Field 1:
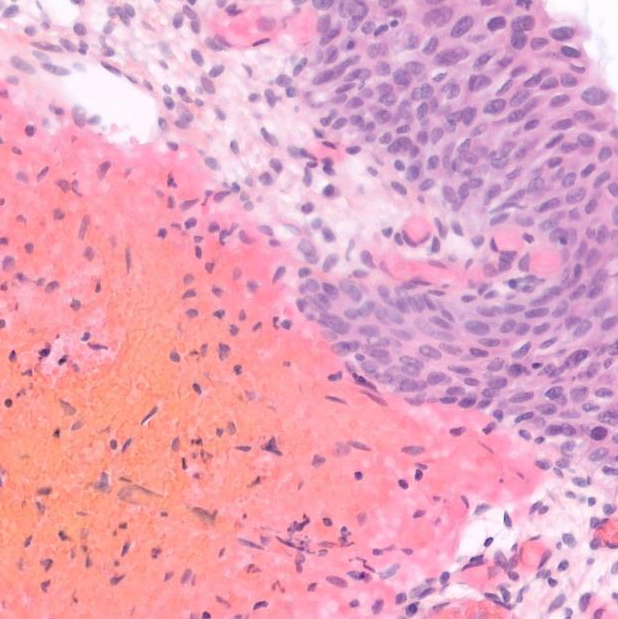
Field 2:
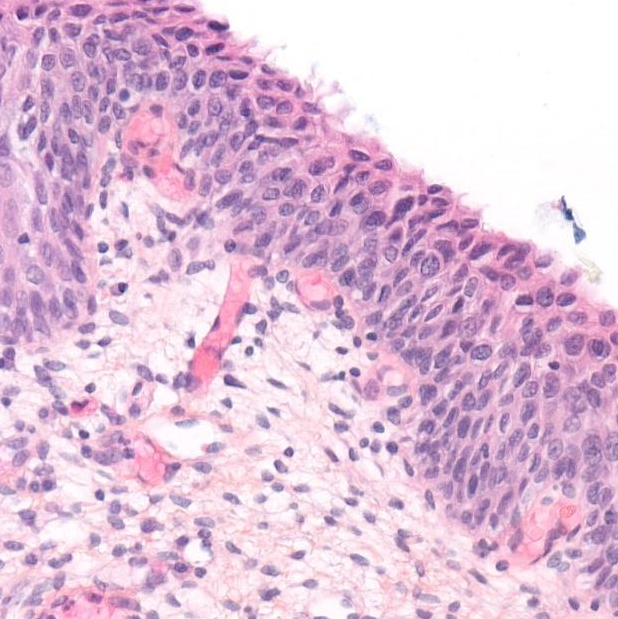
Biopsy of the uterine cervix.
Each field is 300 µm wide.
Field 1: high-grade squamous intraepithelial lesion.
Field 2: high-grade squamous intraepithelial lesion.